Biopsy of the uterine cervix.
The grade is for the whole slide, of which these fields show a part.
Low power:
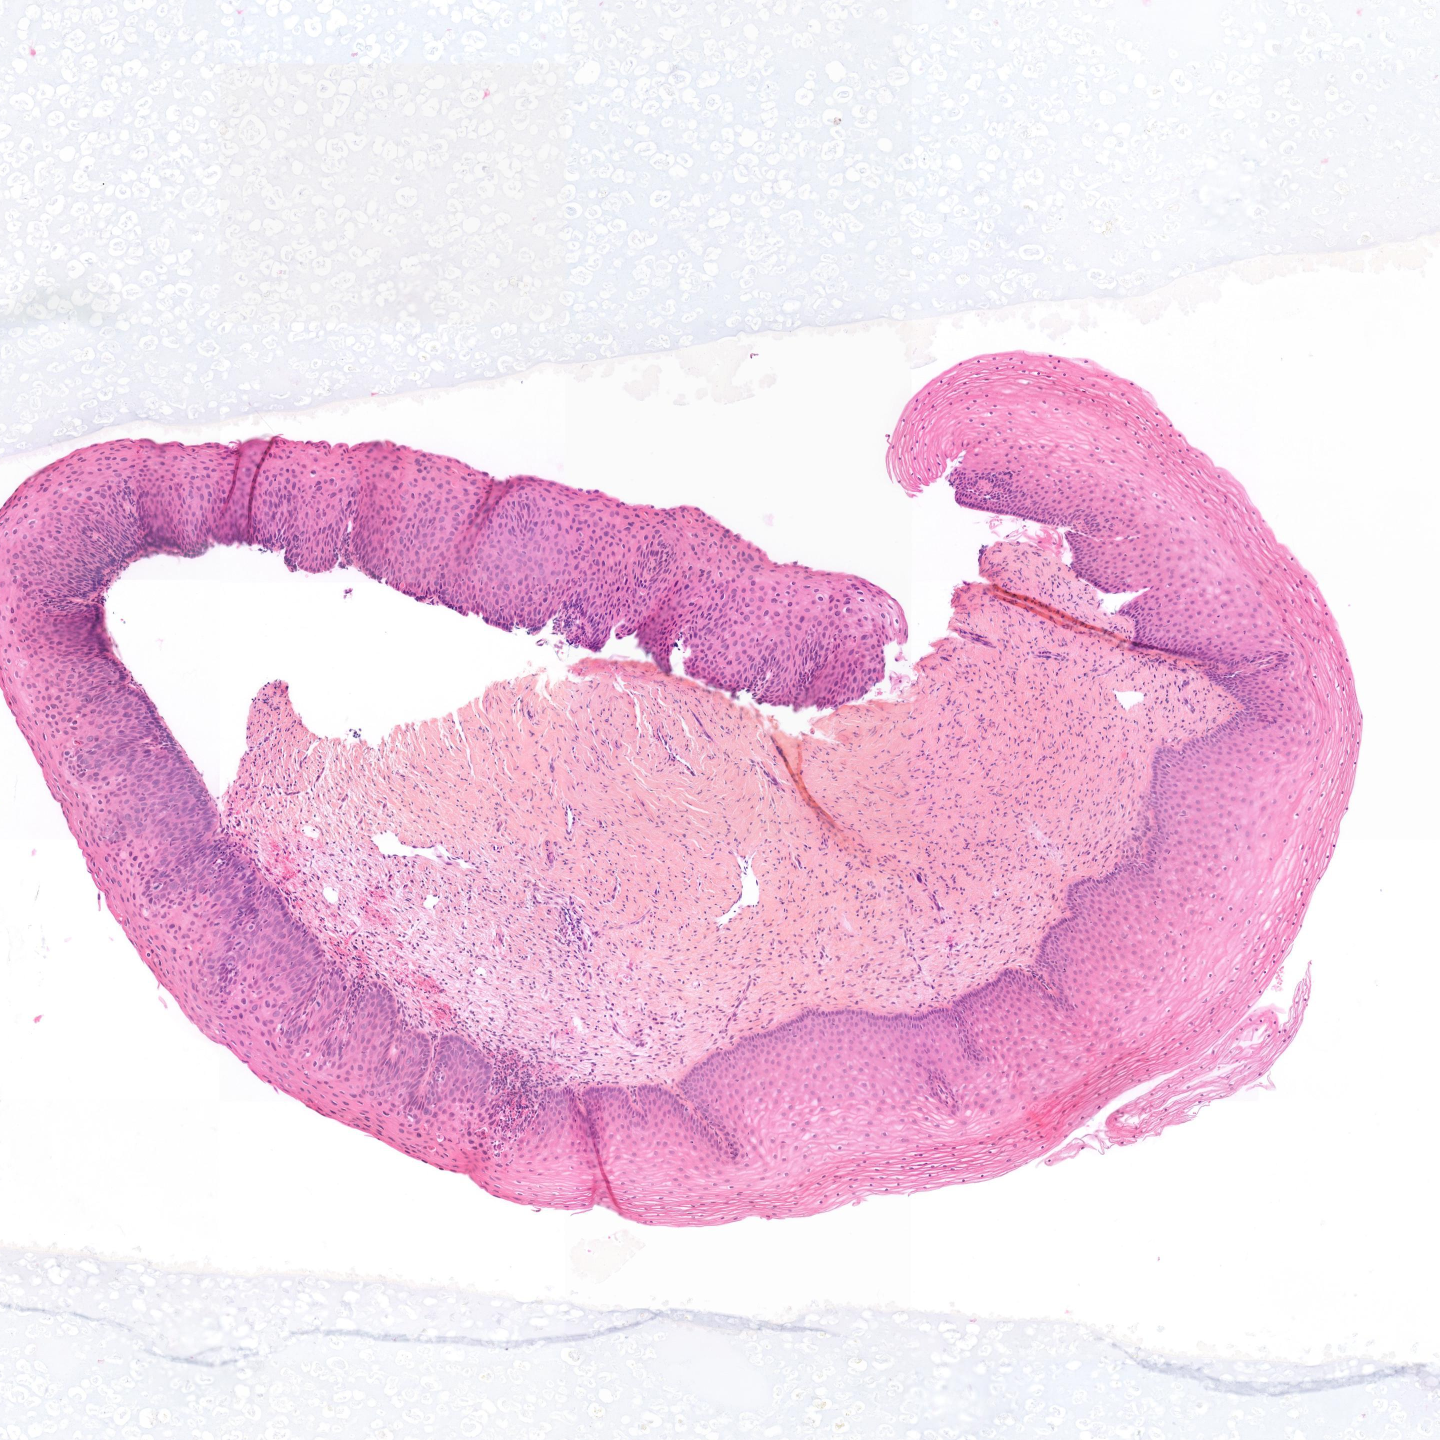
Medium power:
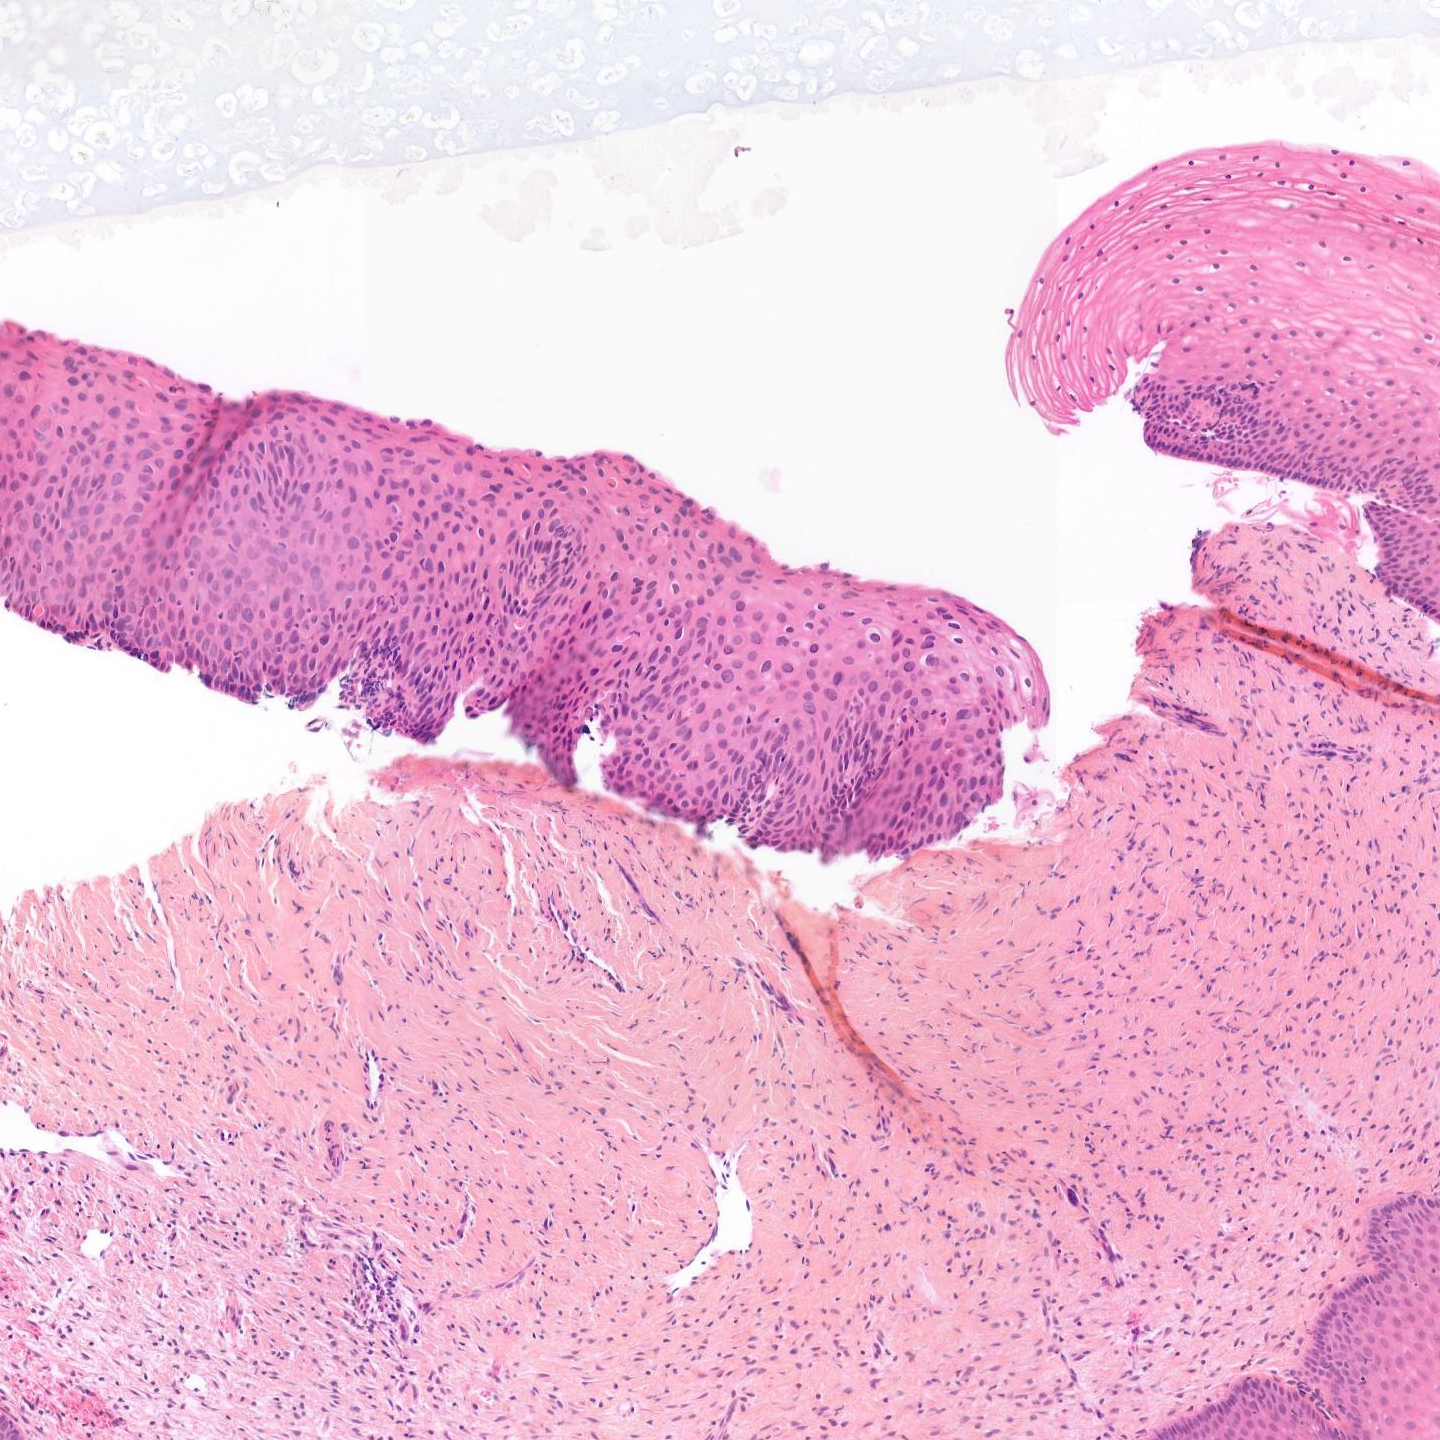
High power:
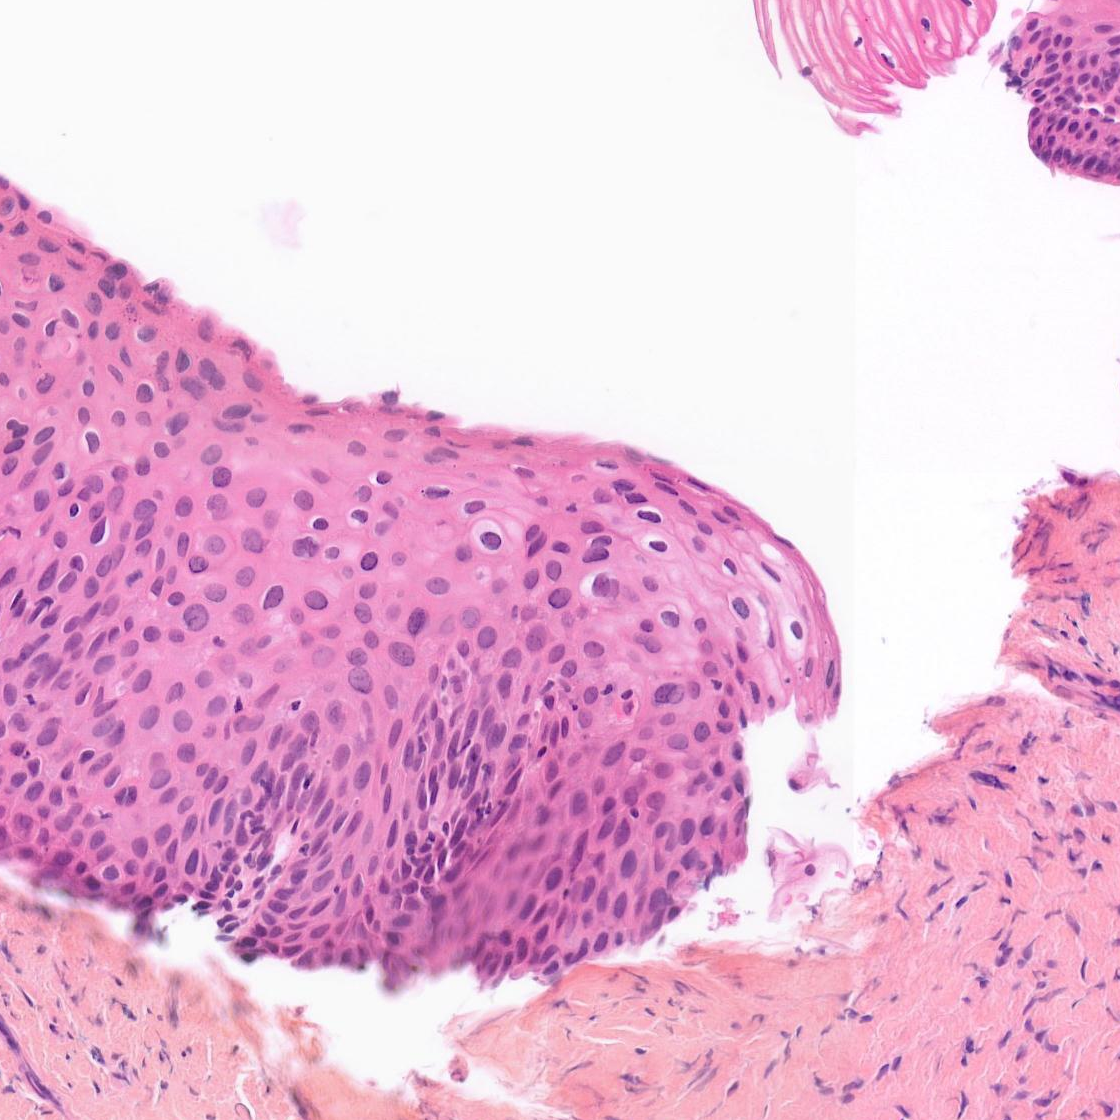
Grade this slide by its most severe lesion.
Most severe finding on the slide: LSIL (low-grade squamous intraepithelial lesion).